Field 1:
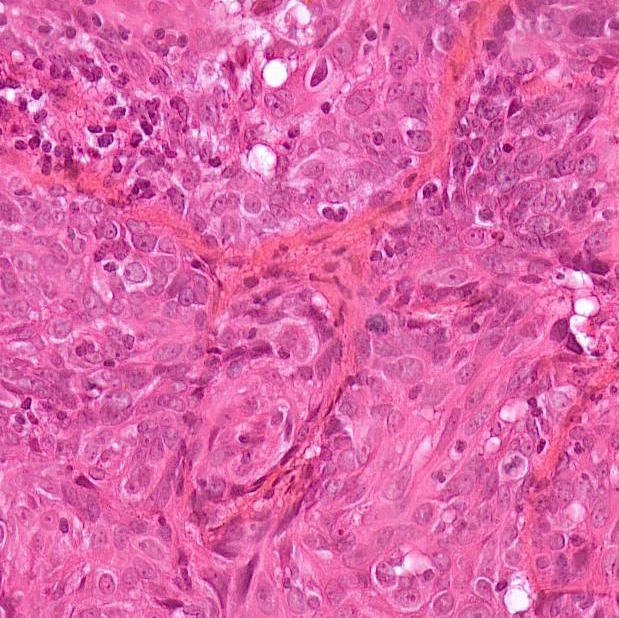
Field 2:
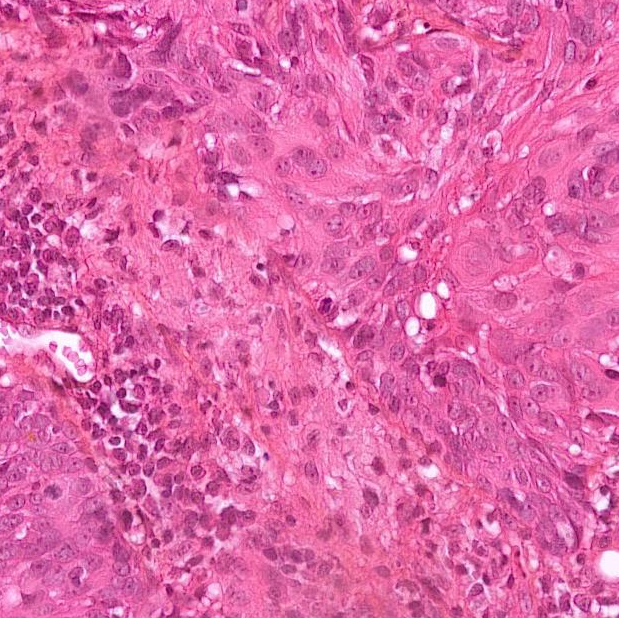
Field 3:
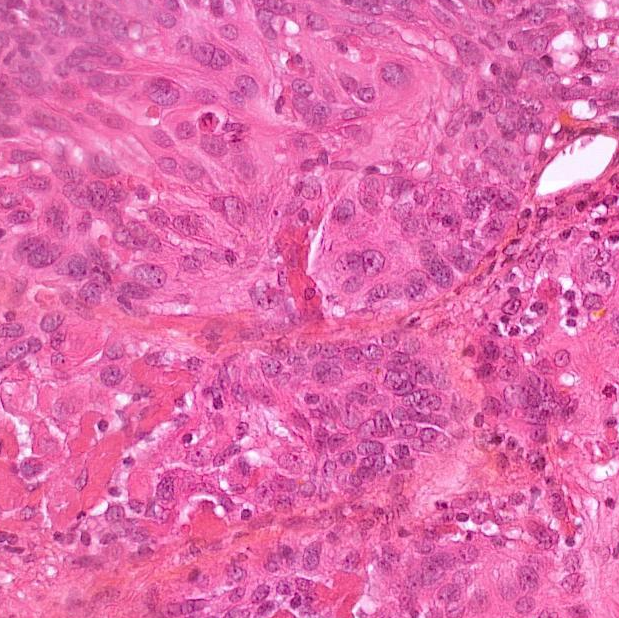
Cervical biopsy.
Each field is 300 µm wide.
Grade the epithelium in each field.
Field 1: invasive cancer (squamous carcinoma).
Field 2: invasive cancer (squamous carcinoma).
Field 3: invasive cancer (squamous carcinoma).